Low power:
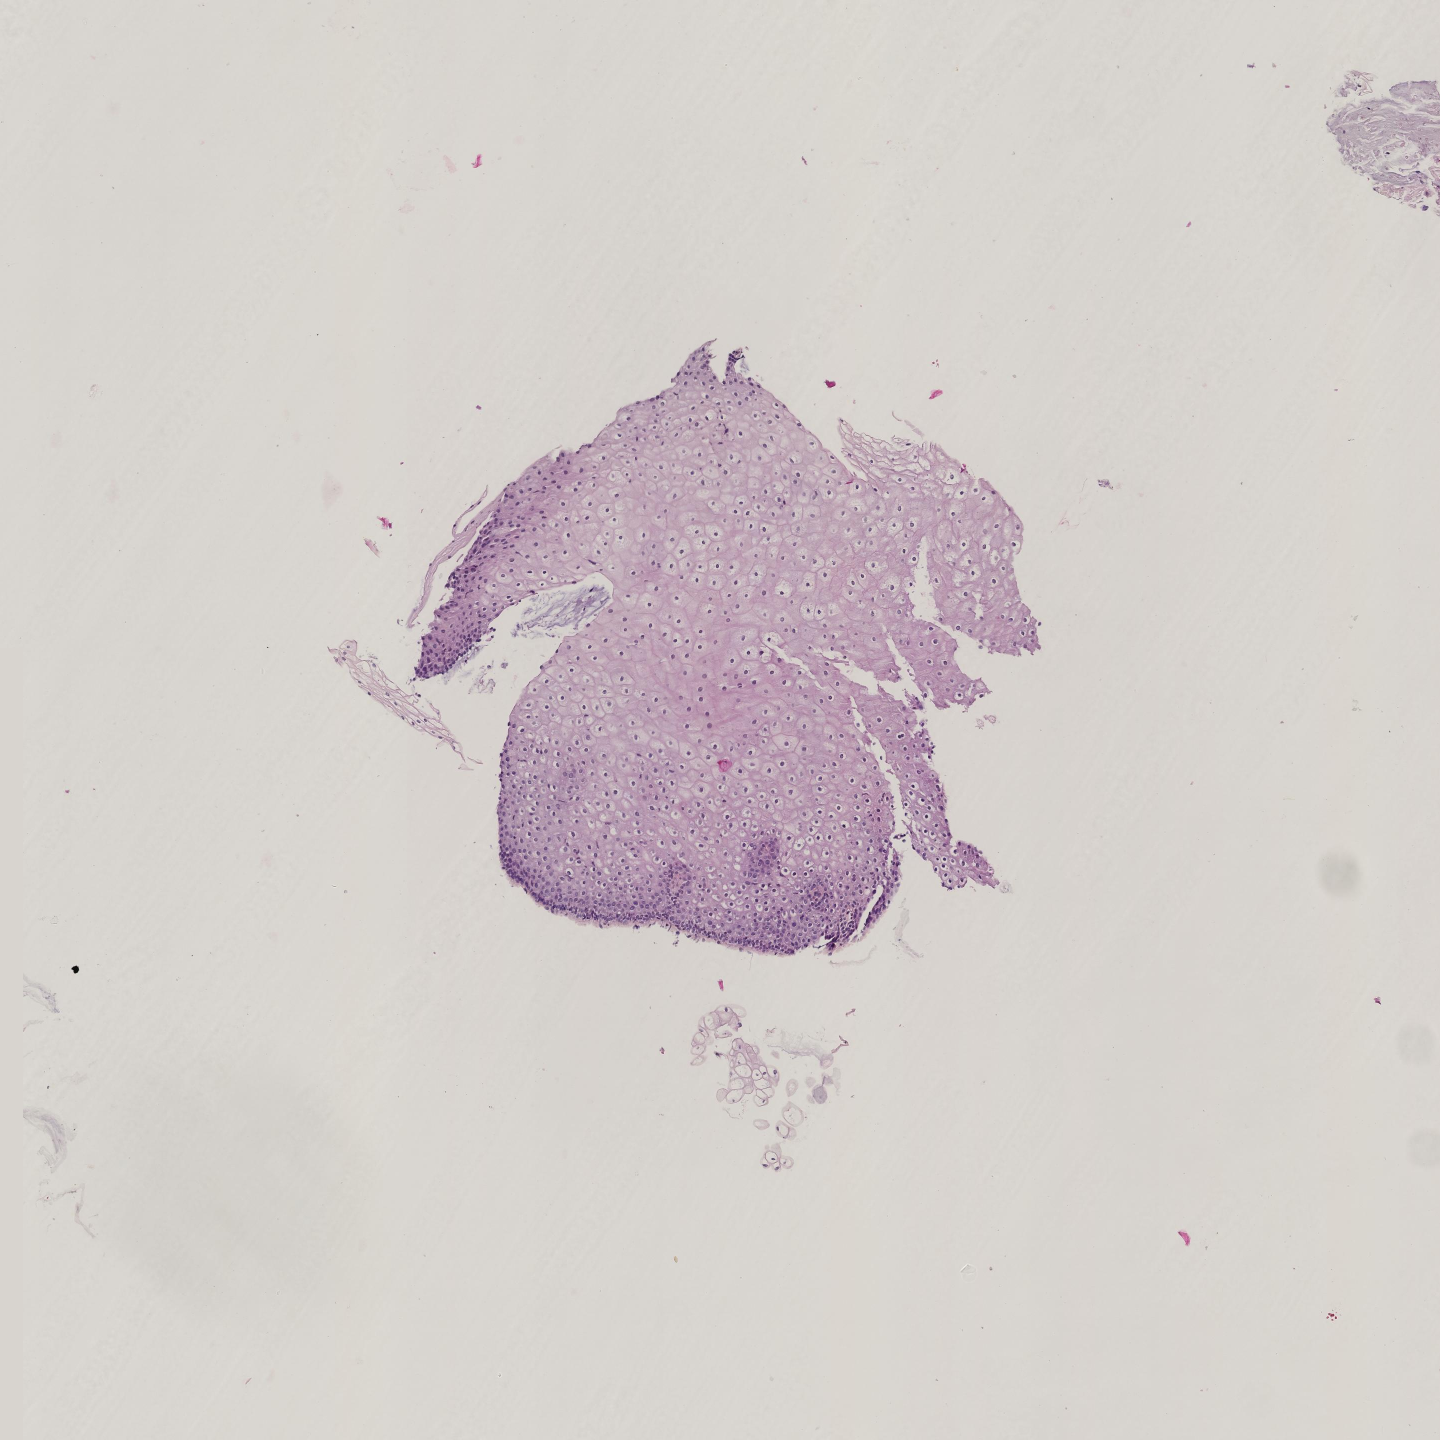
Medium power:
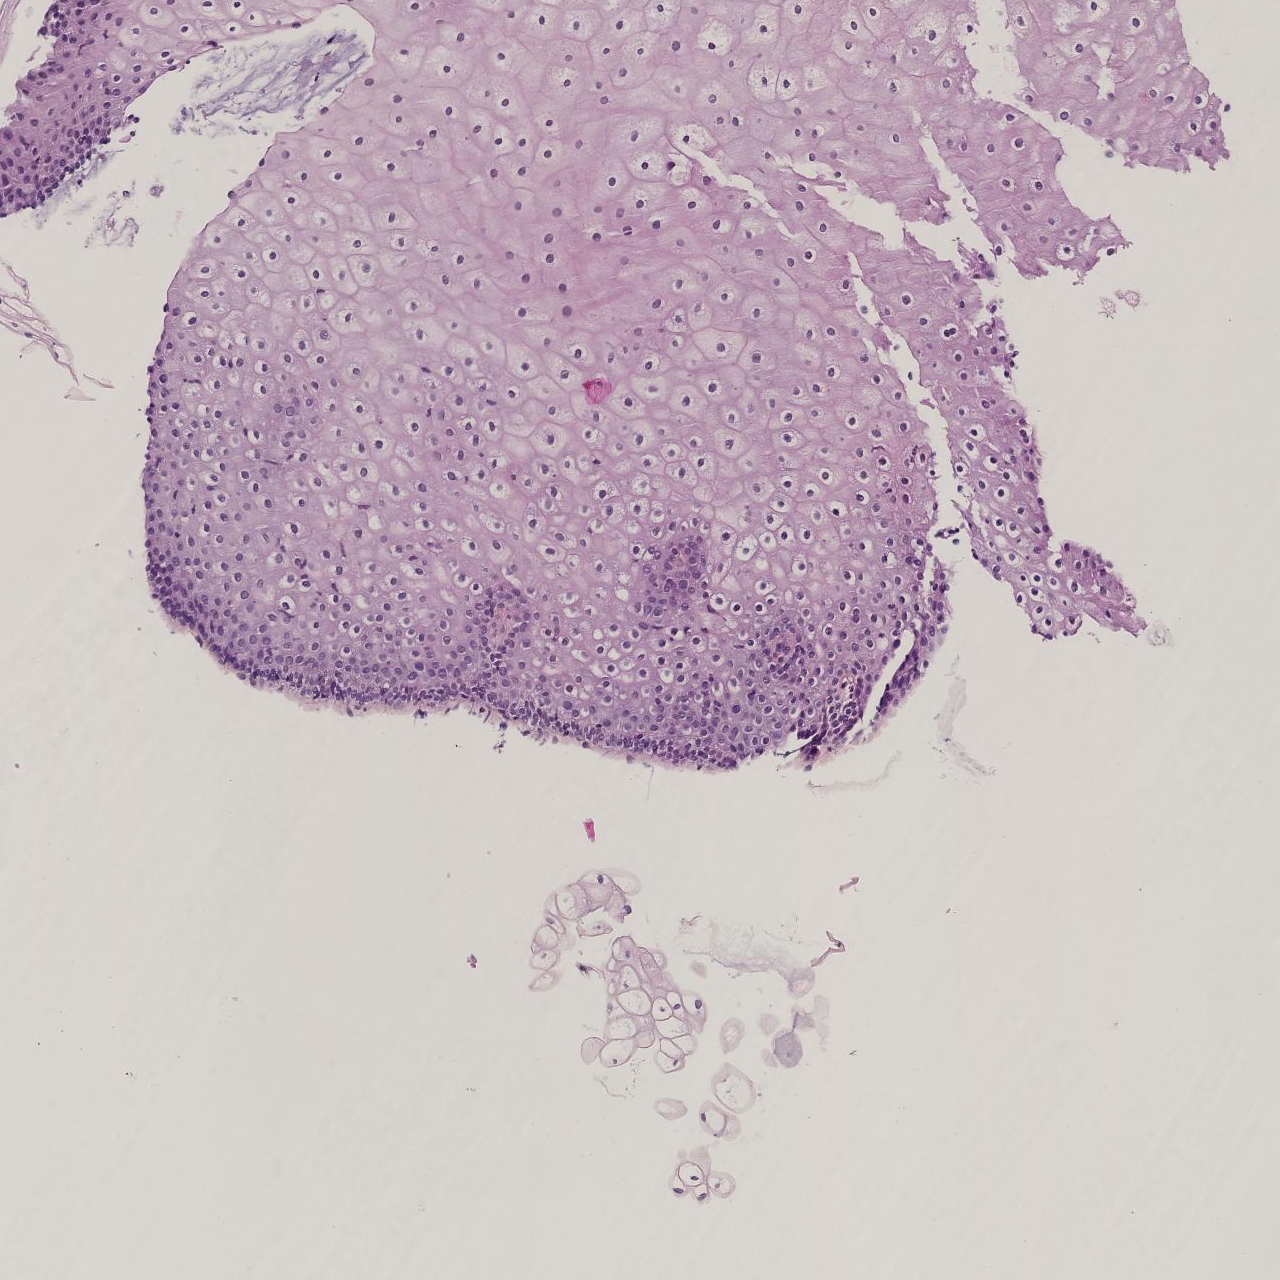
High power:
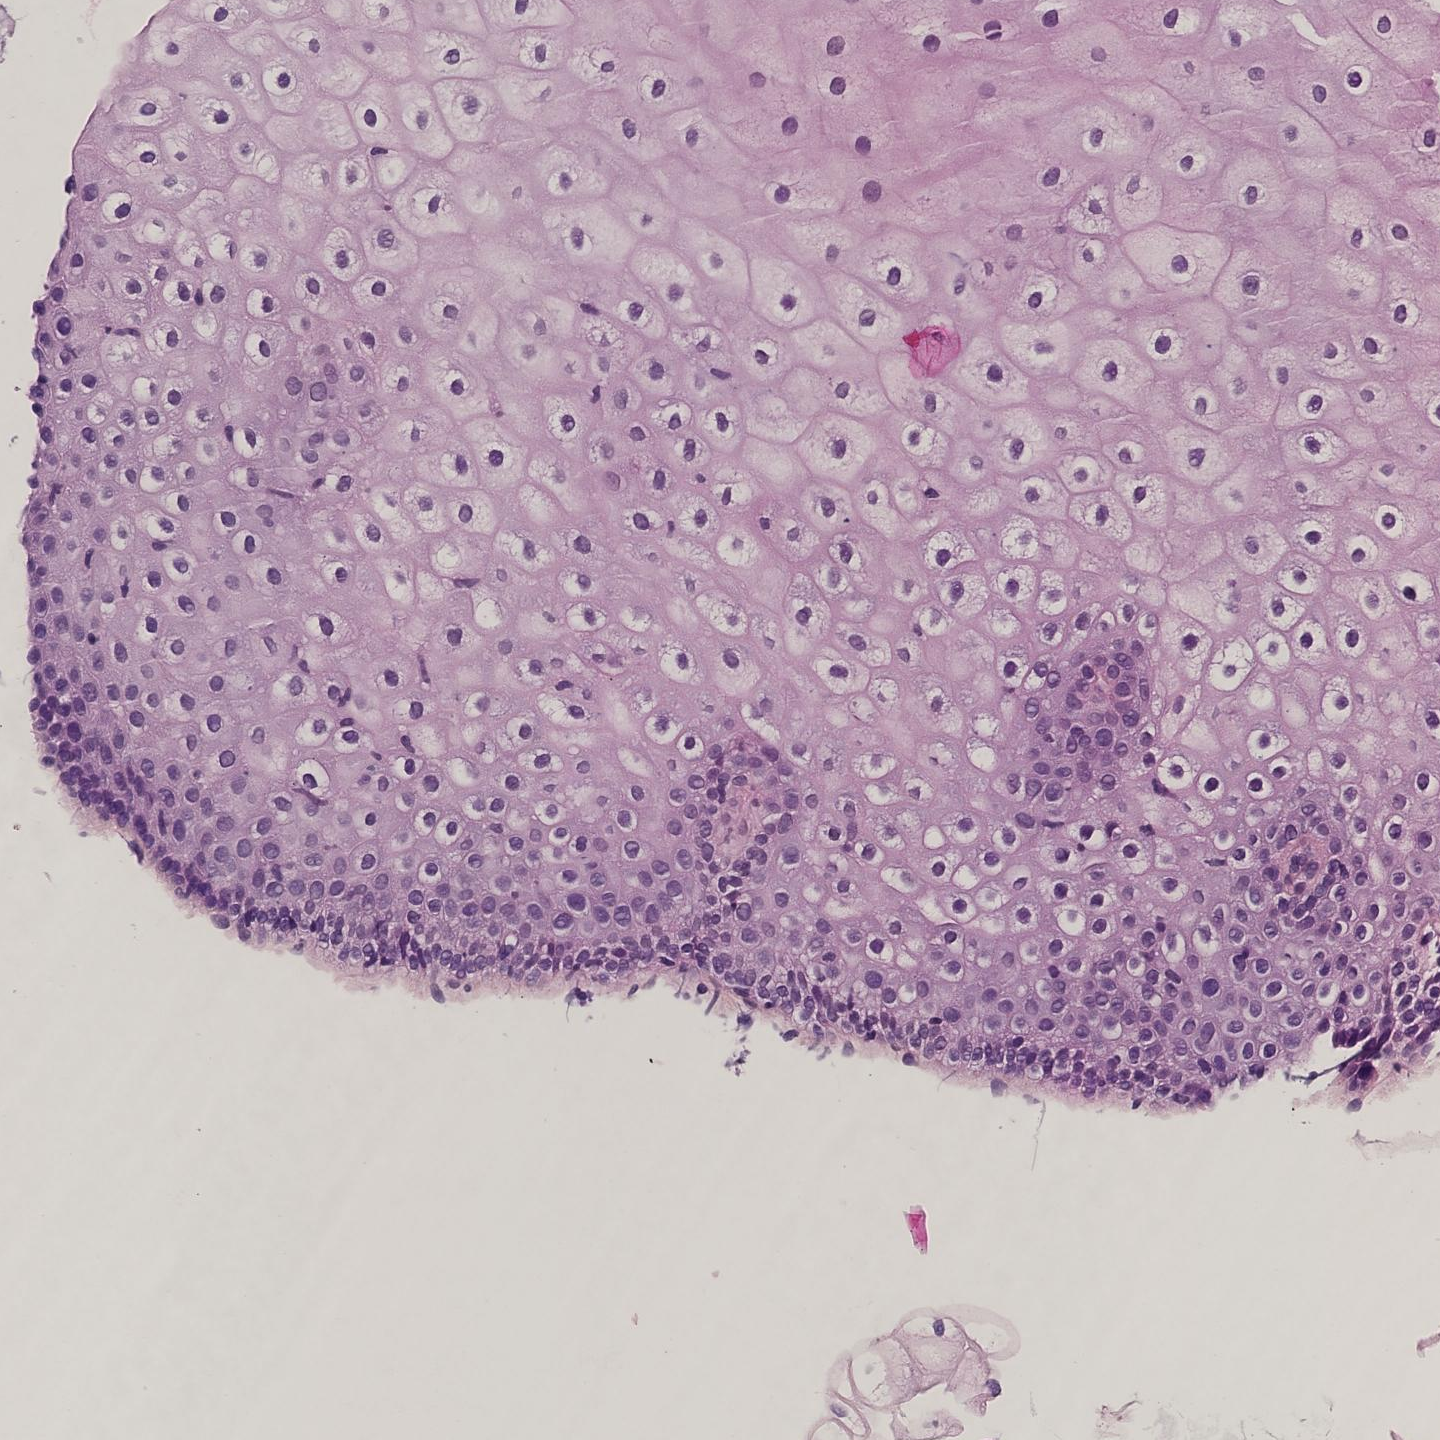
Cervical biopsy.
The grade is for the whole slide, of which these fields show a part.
Benign (normal or subnormal).